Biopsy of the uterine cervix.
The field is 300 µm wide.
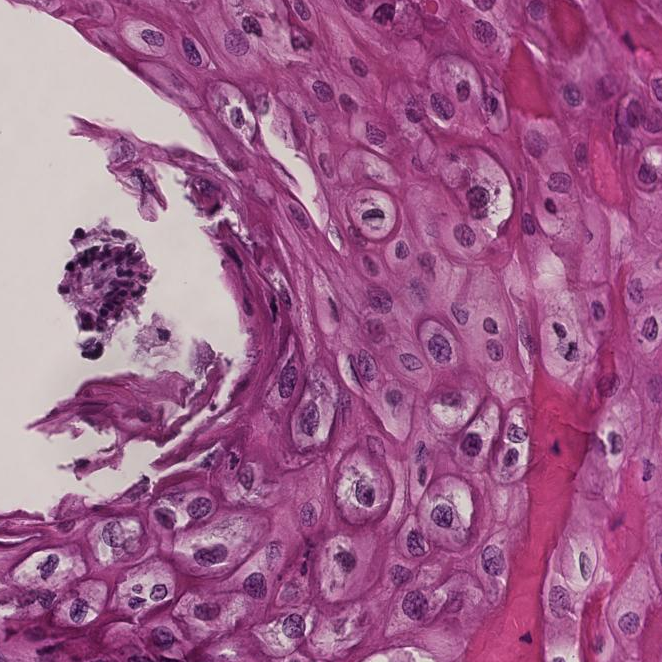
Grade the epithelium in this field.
LSIL (low-grade squamous intraepithelial lesion).